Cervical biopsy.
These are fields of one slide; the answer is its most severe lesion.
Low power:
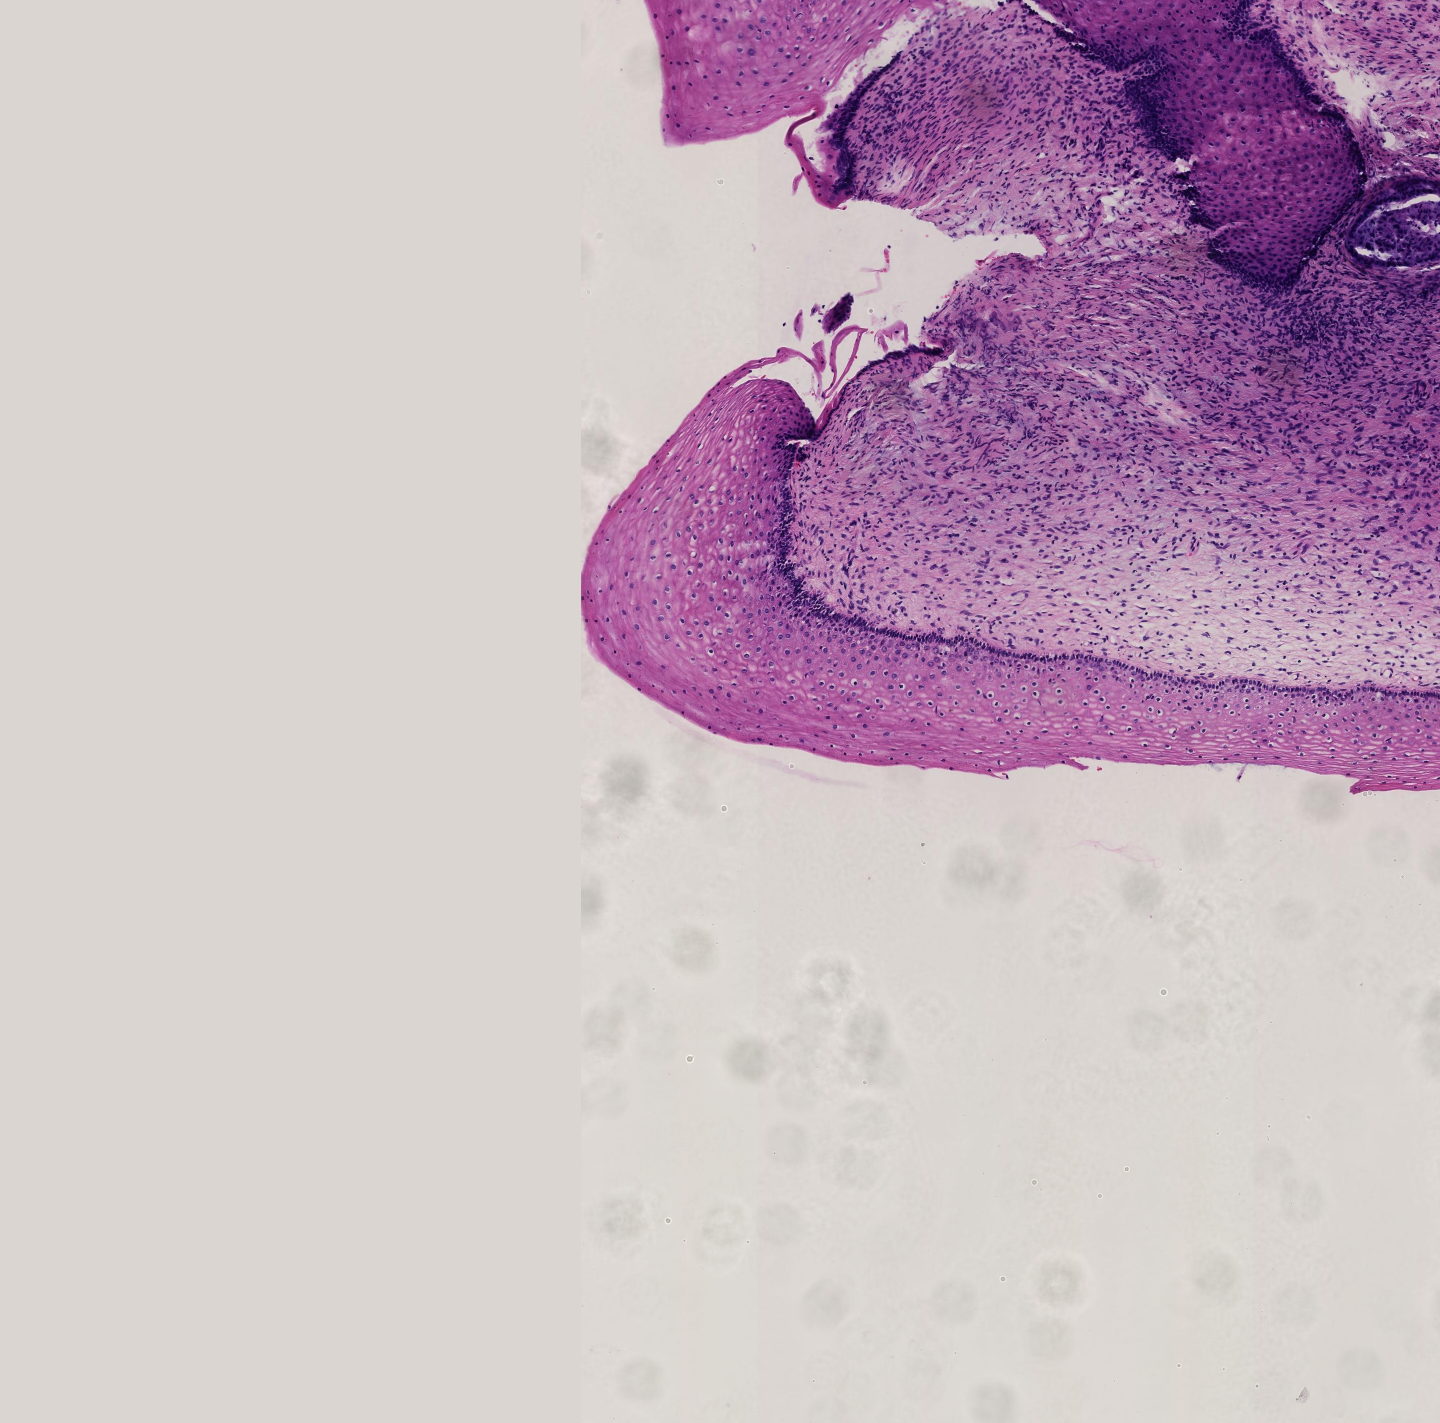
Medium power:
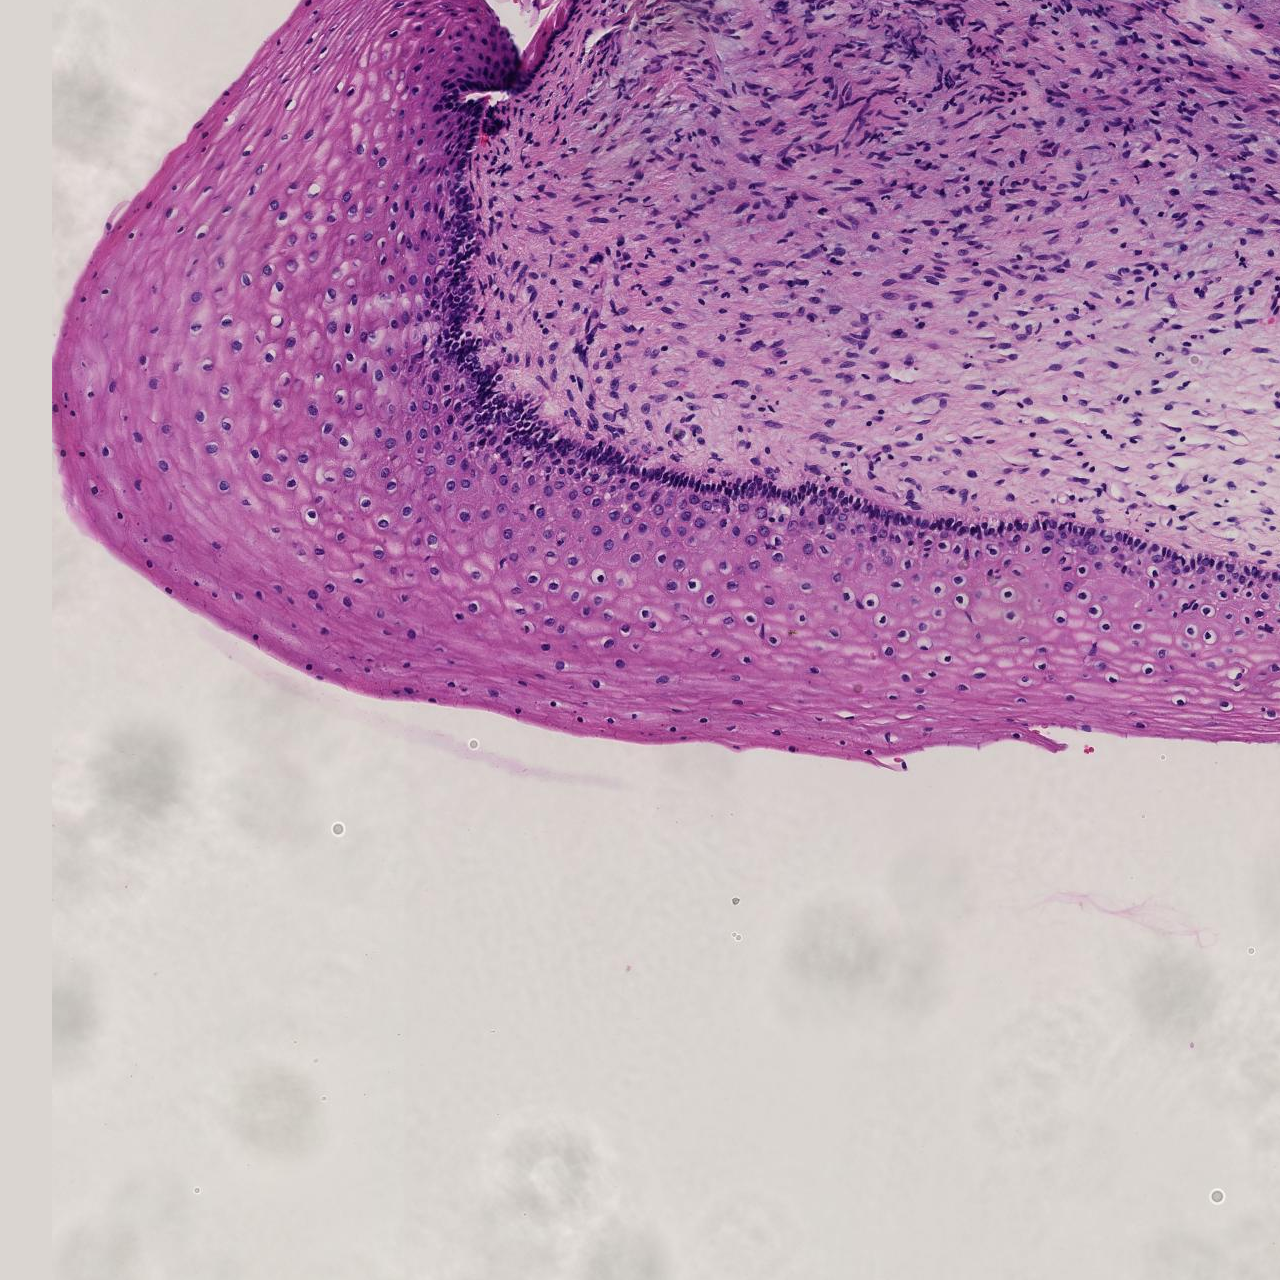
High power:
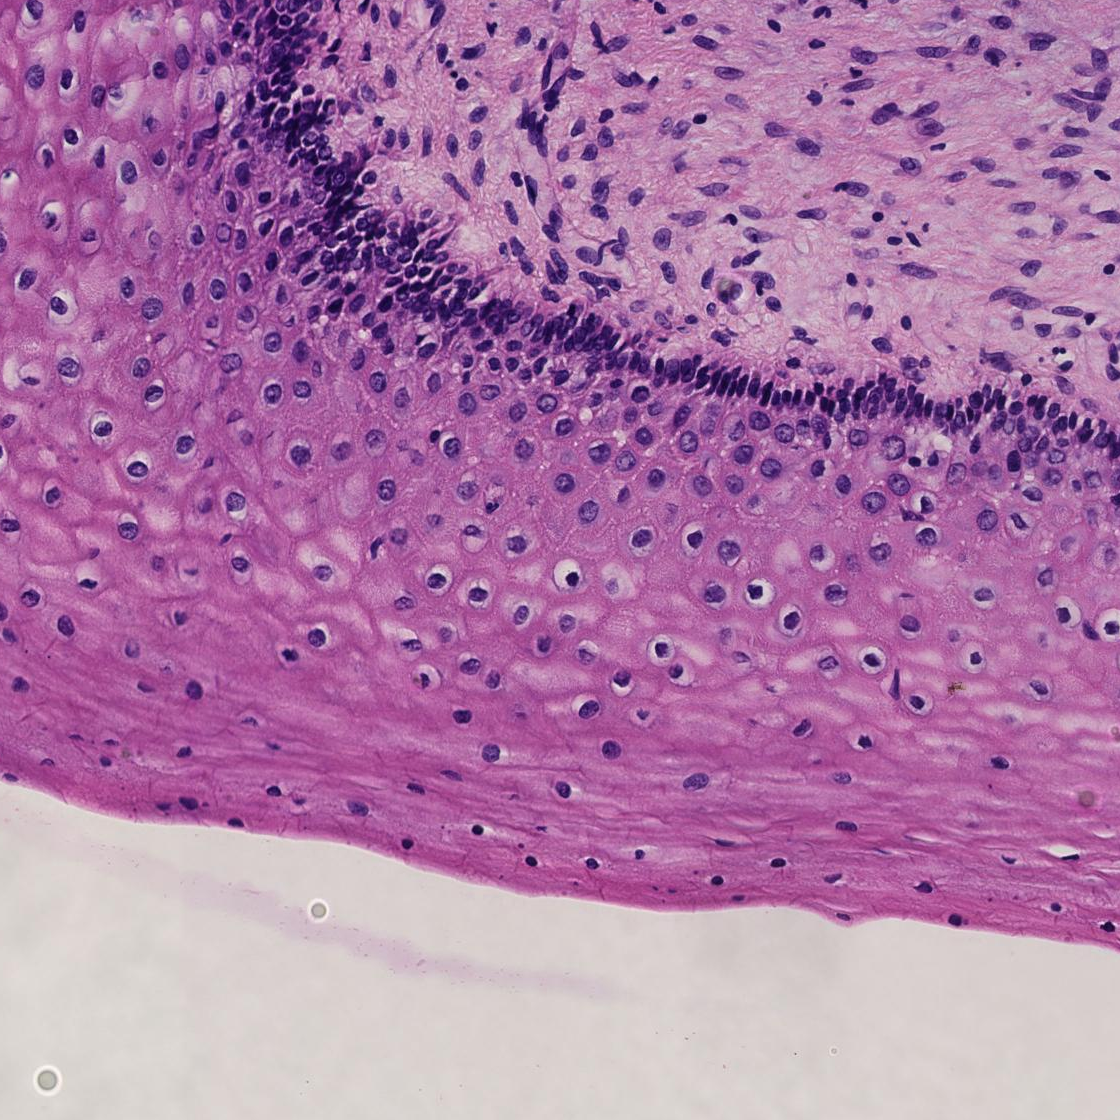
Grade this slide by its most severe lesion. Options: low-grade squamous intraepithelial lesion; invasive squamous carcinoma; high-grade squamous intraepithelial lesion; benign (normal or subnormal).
Benign (normal or subnormal).